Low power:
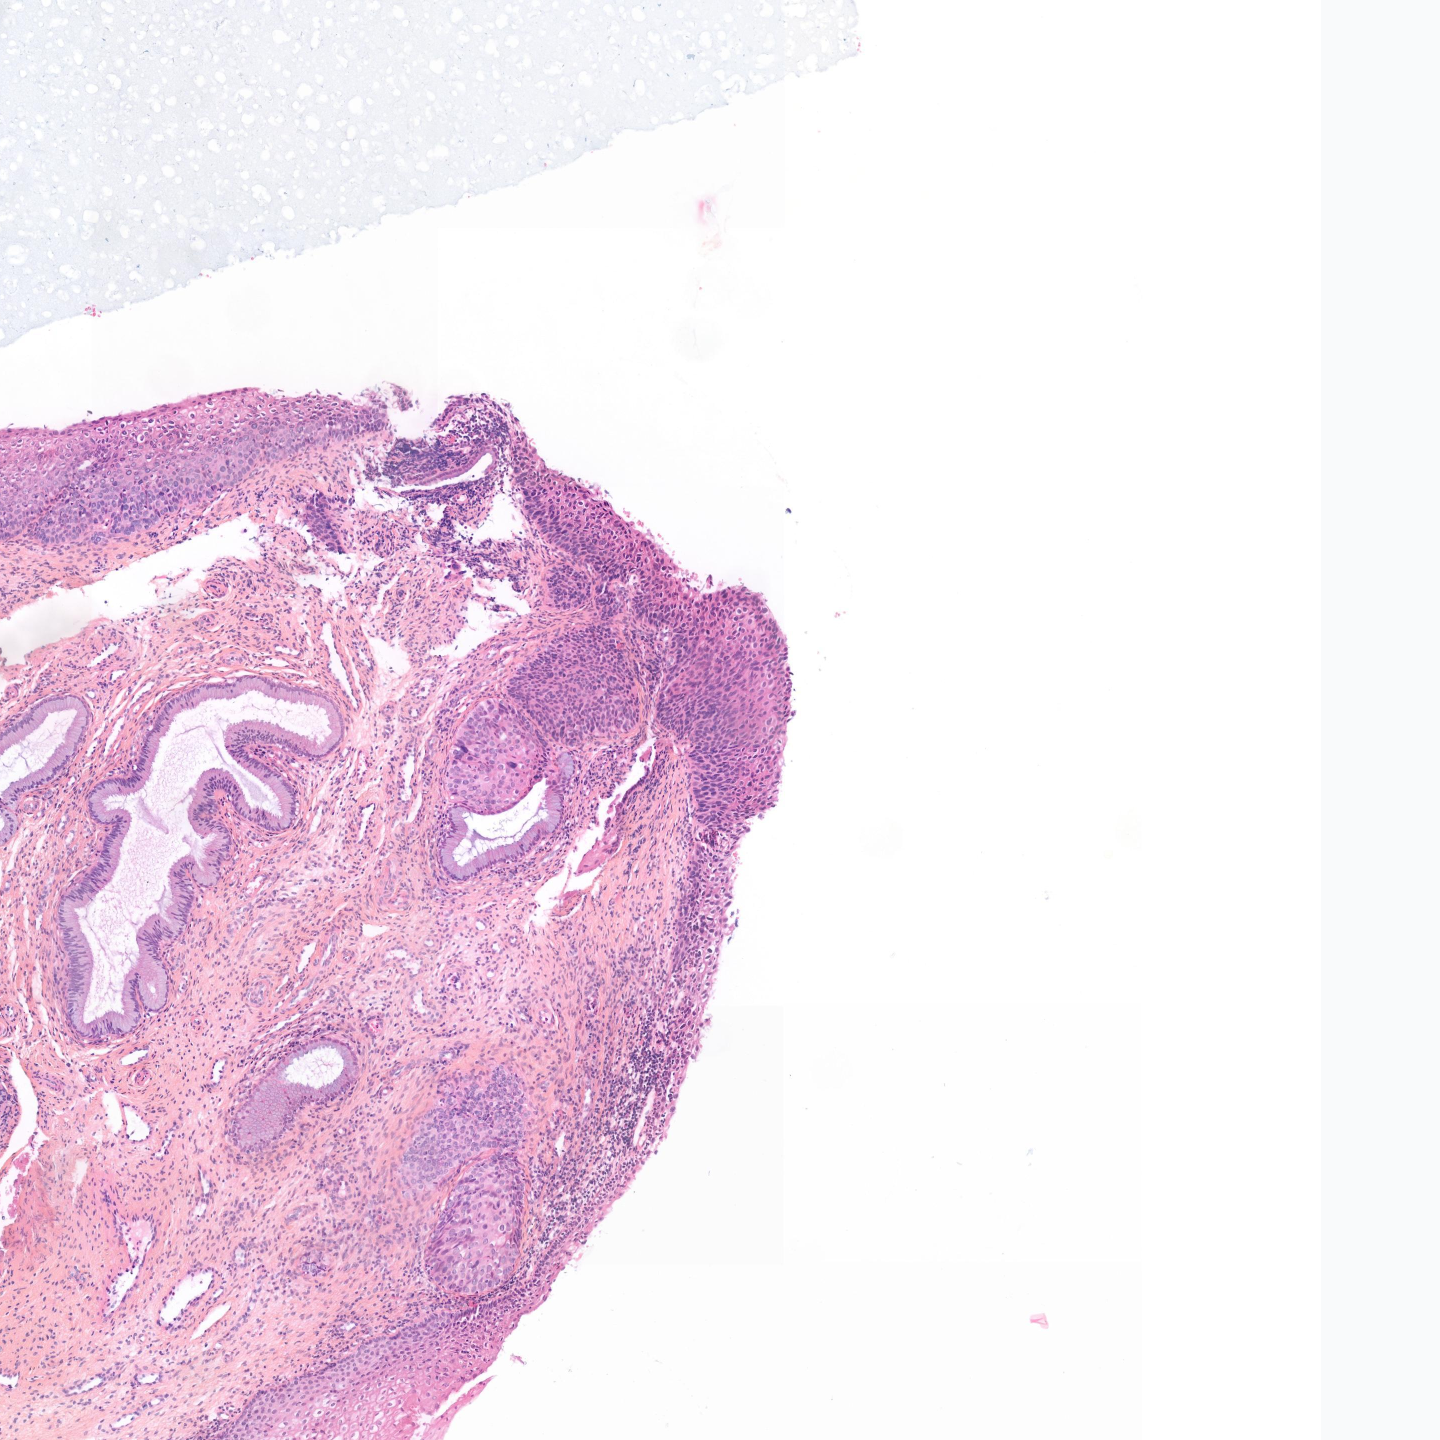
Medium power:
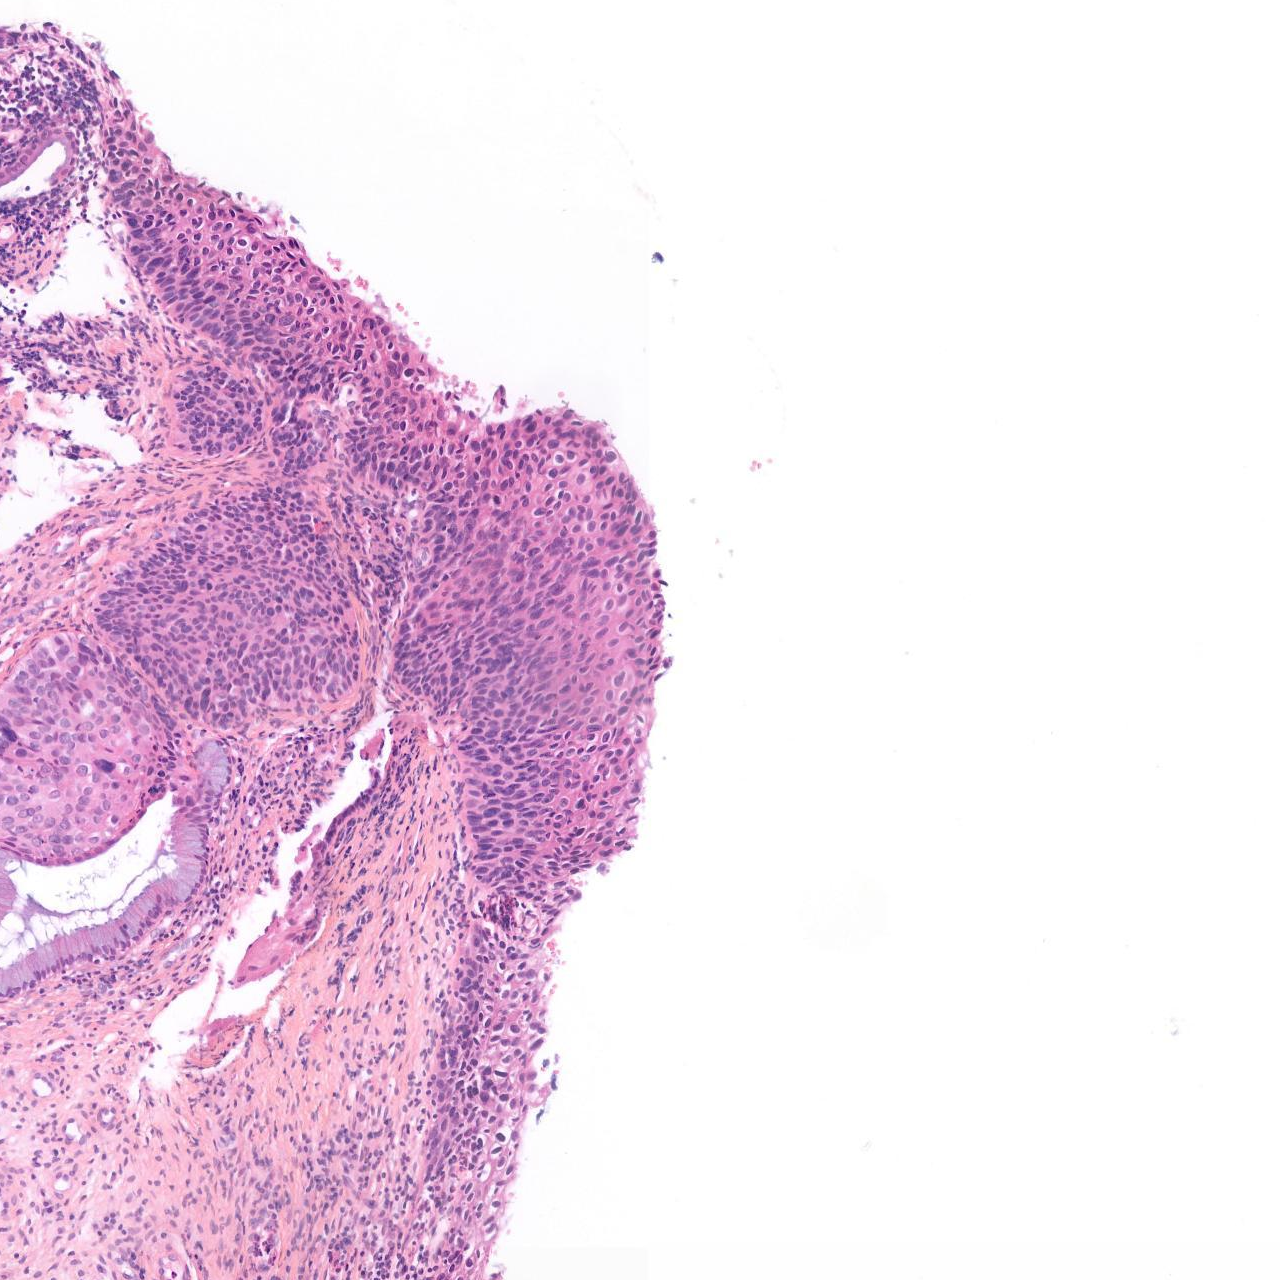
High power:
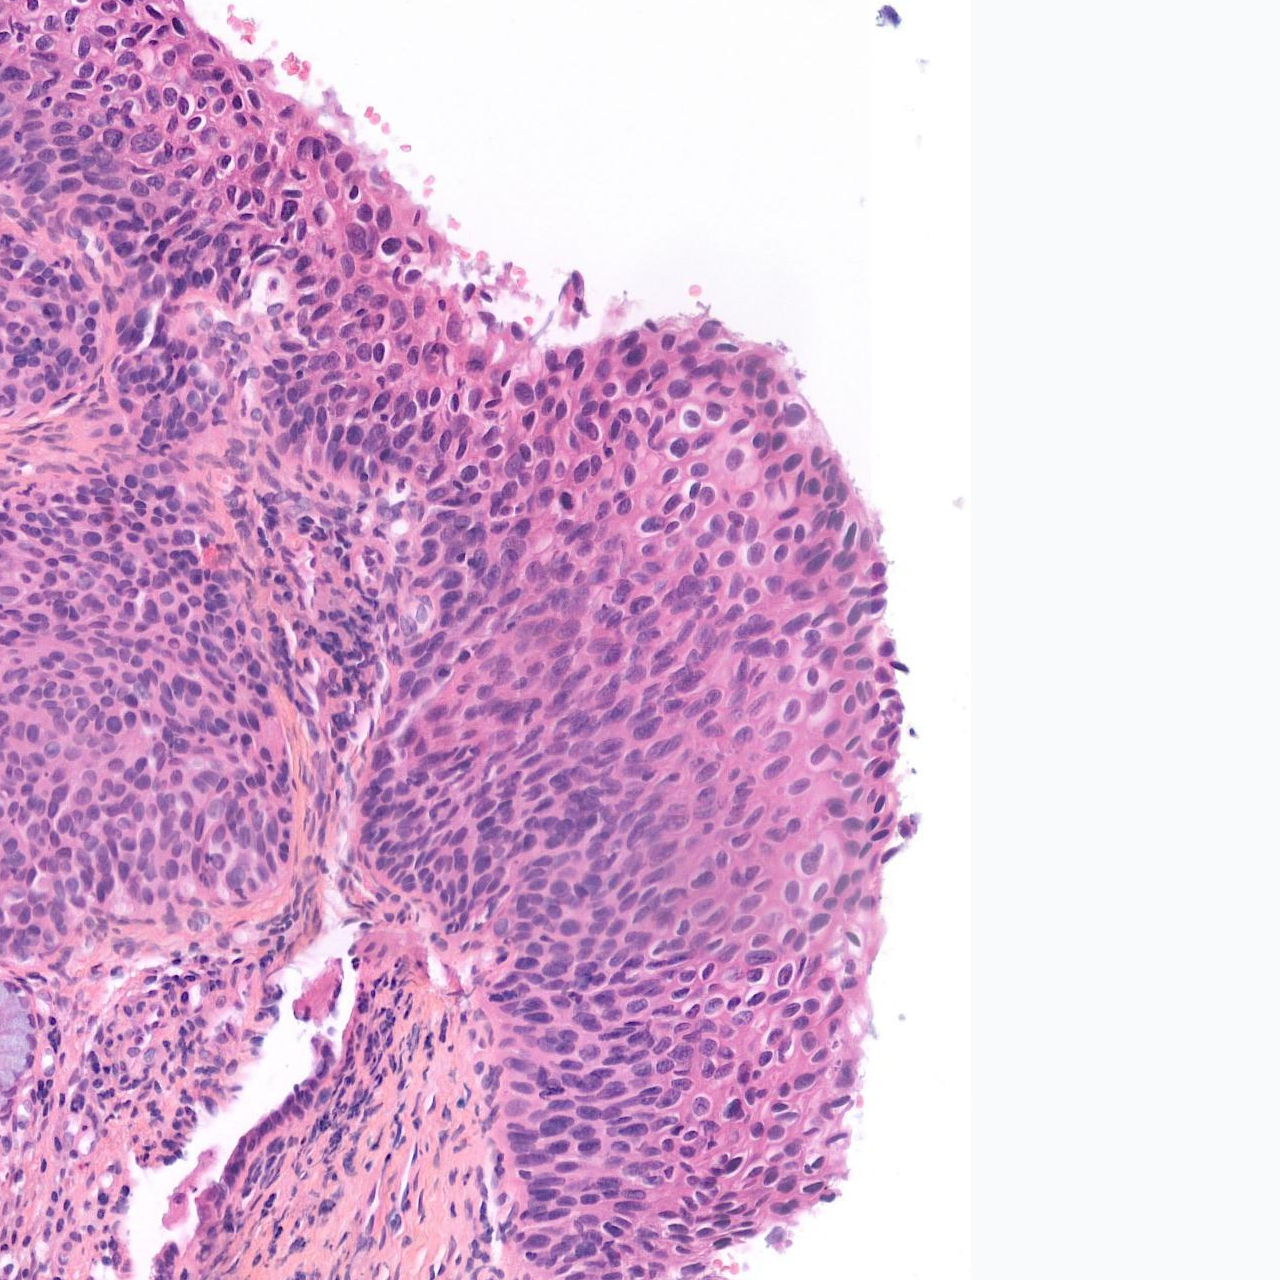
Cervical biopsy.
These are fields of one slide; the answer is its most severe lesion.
HSIL (high-grade squamous intraepithelial lesion).